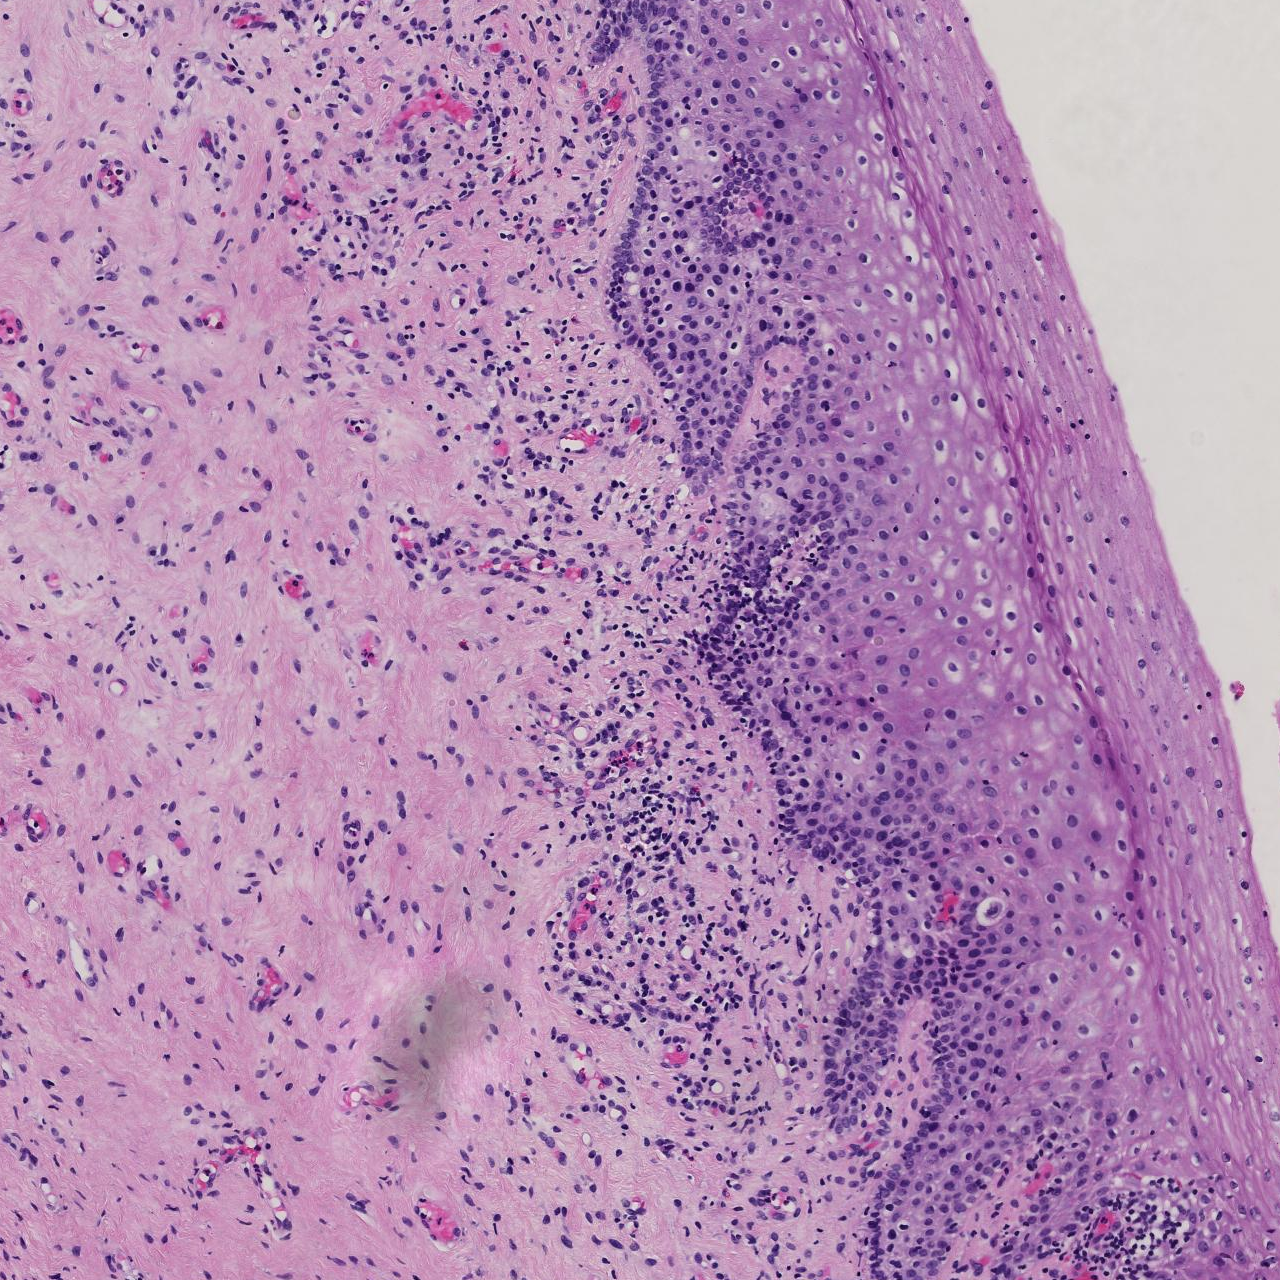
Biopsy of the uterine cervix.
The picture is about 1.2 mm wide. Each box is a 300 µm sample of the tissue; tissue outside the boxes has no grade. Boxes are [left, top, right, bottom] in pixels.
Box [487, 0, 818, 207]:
Benign.
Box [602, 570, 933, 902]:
Benign.